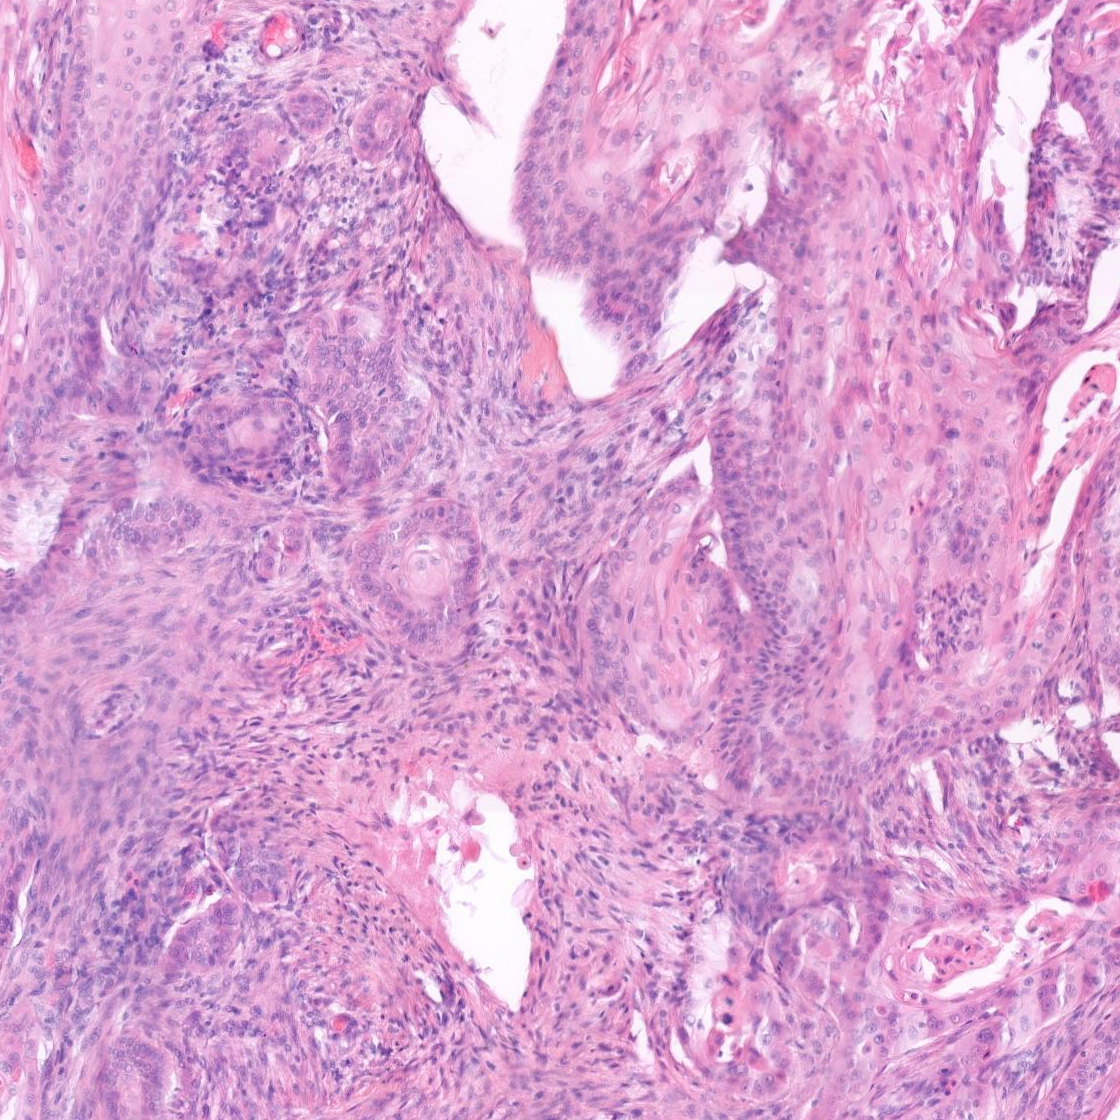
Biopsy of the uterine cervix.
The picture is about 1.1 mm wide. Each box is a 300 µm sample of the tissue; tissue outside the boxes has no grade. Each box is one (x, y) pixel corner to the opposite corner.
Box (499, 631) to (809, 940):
Invasive squamous carcinoma.